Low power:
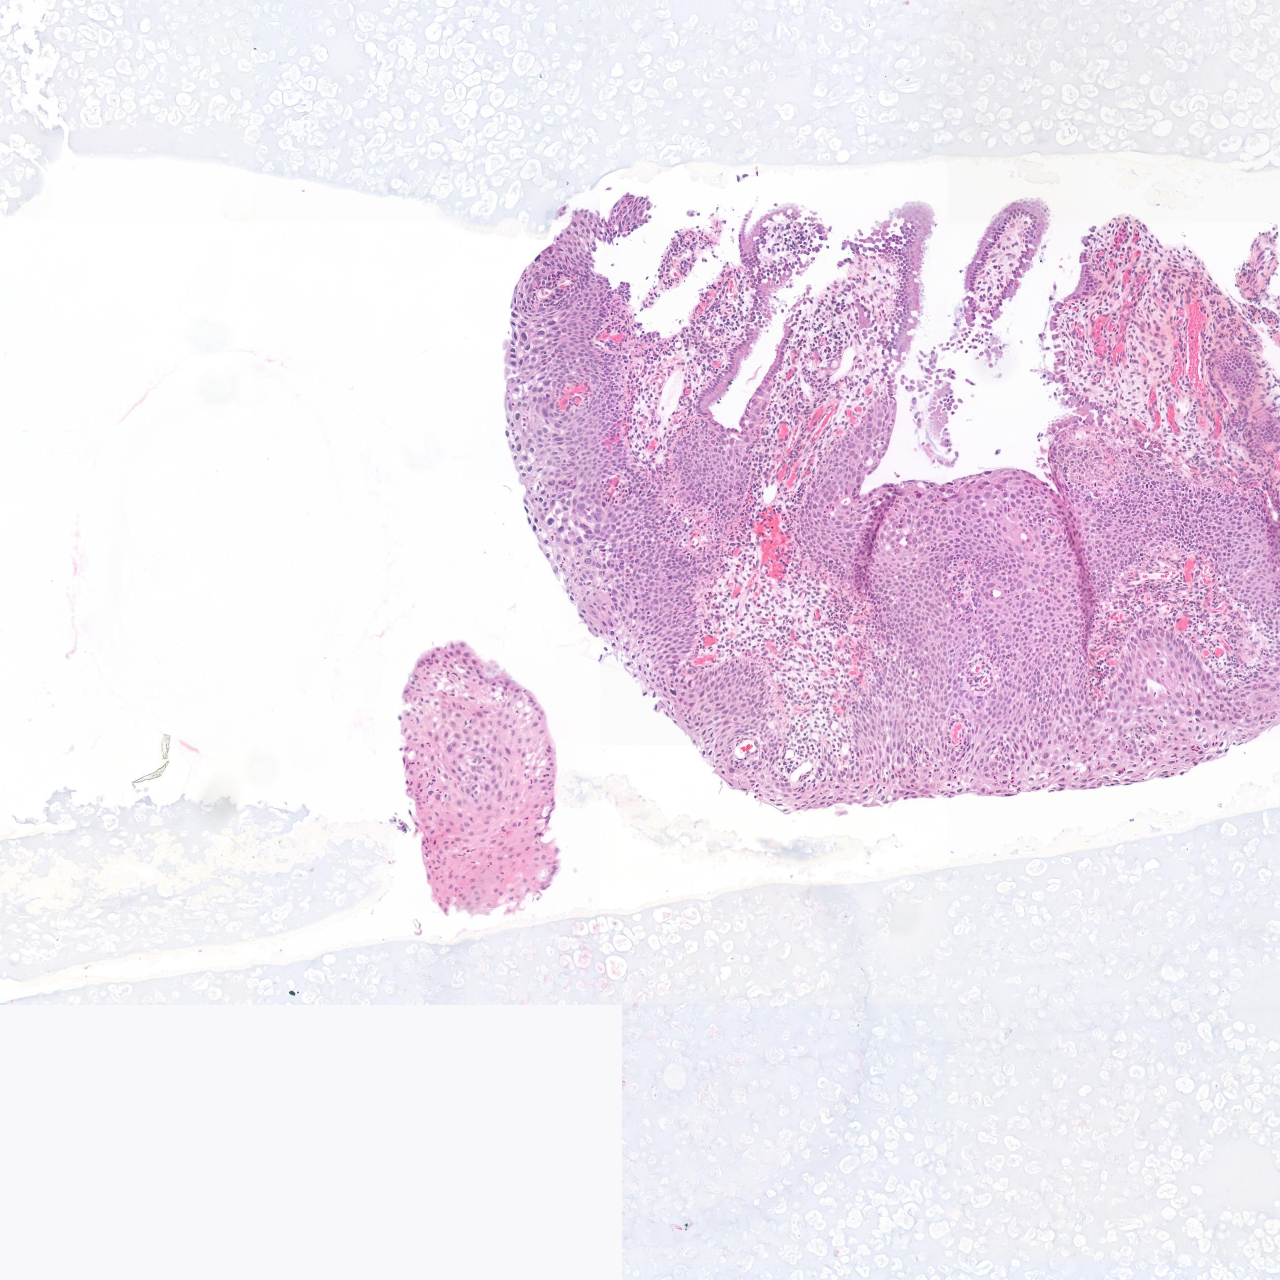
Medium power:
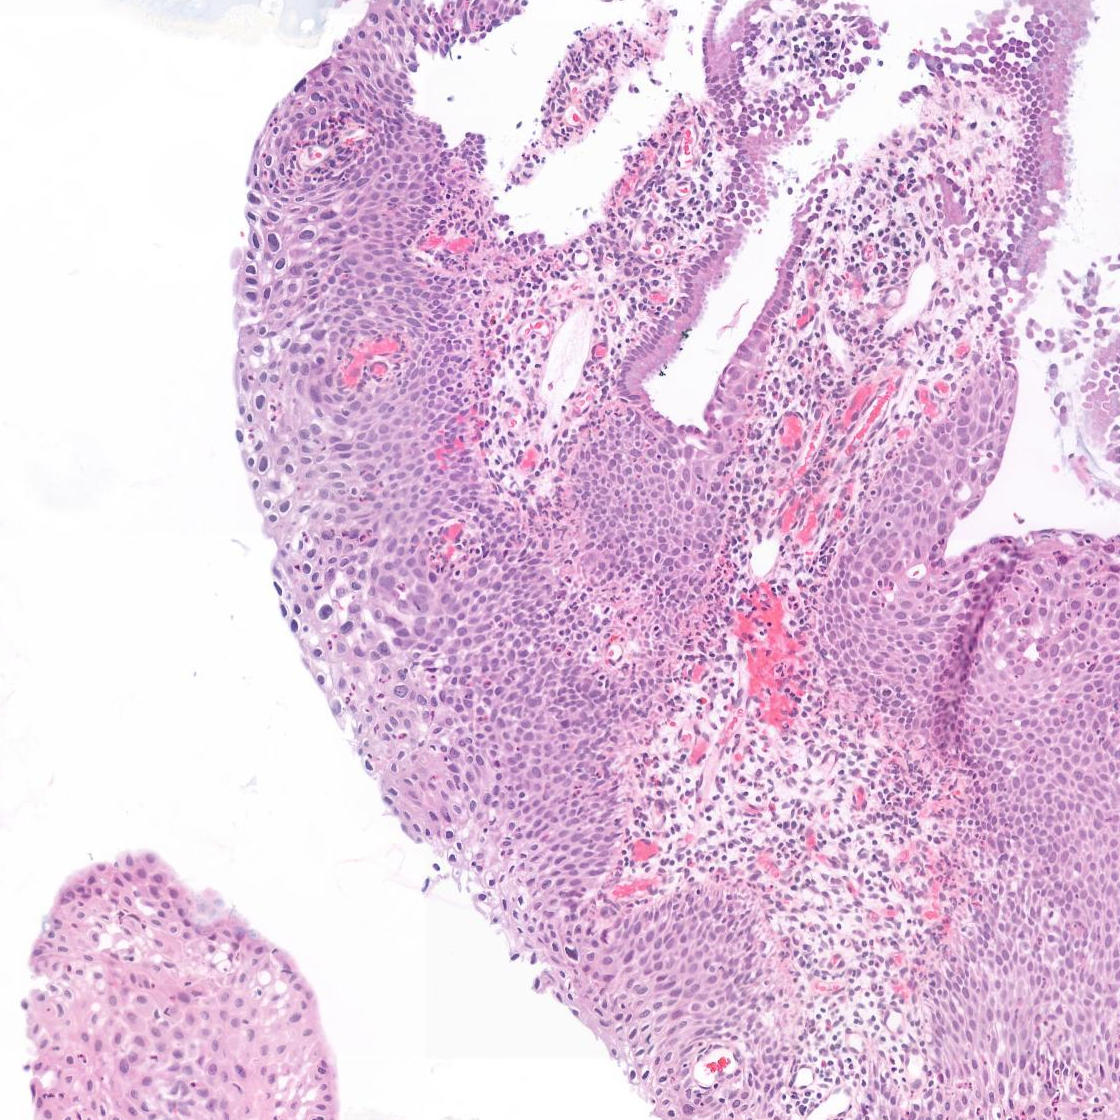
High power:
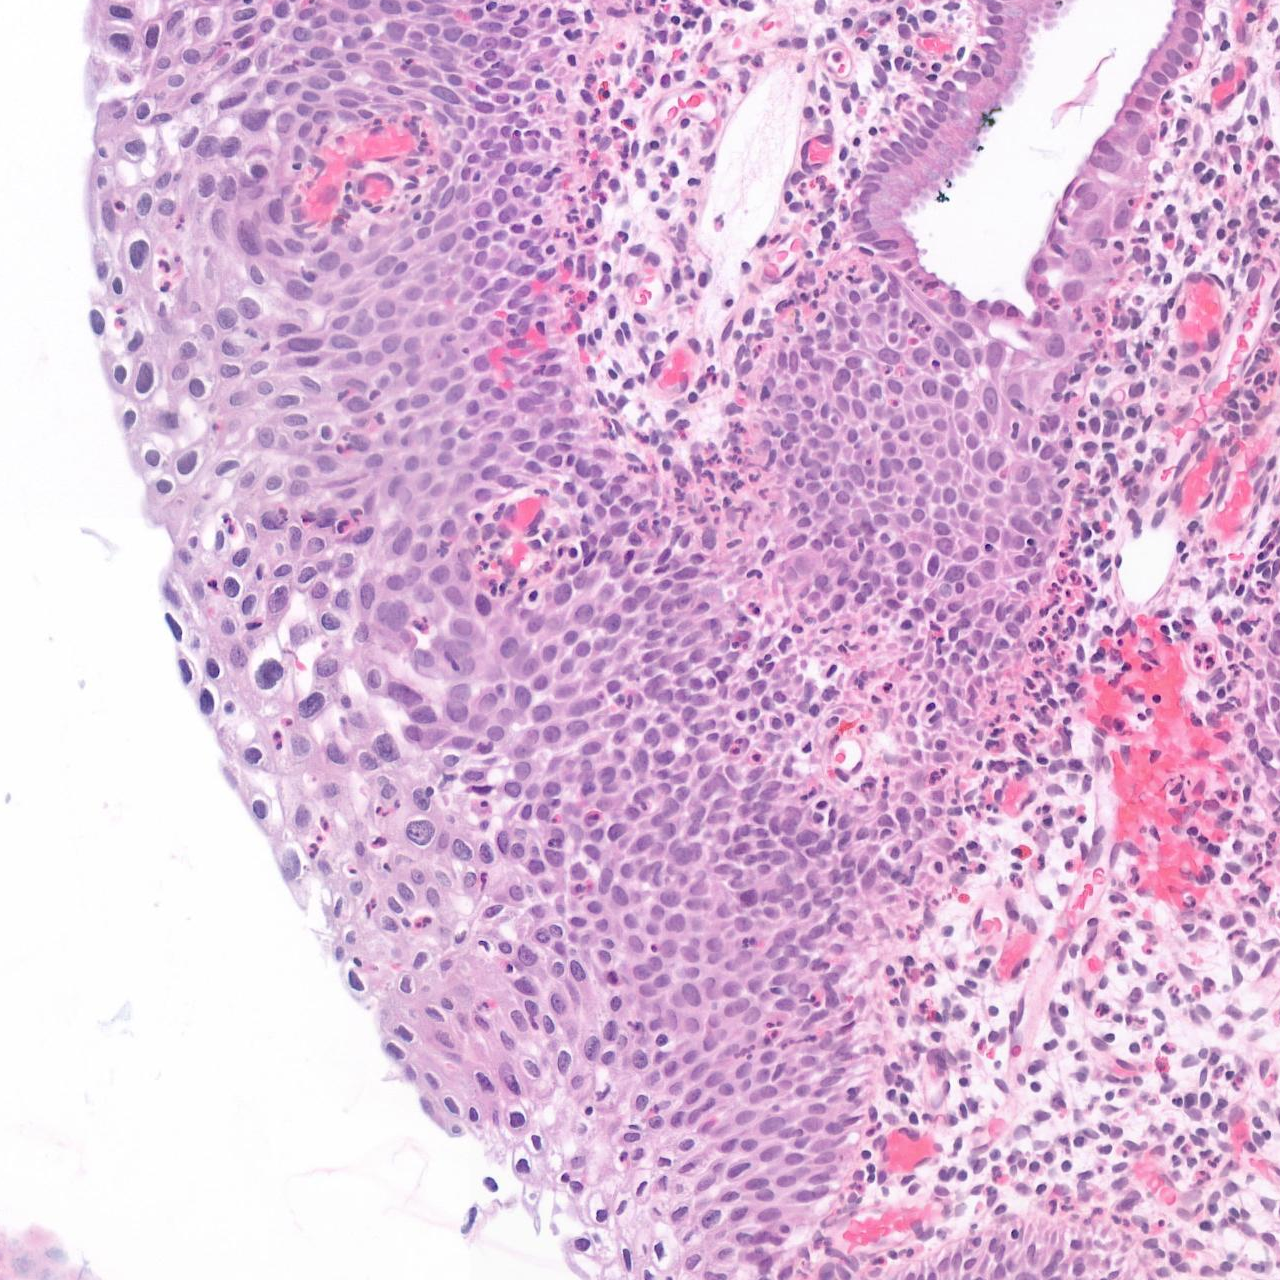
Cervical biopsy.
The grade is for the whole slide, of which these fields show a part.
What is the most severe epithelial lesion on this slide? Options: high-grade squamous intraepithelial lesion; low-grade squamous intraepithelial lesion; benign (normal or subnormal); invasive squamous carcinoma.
High-grade squamous intraepithelial lesion.